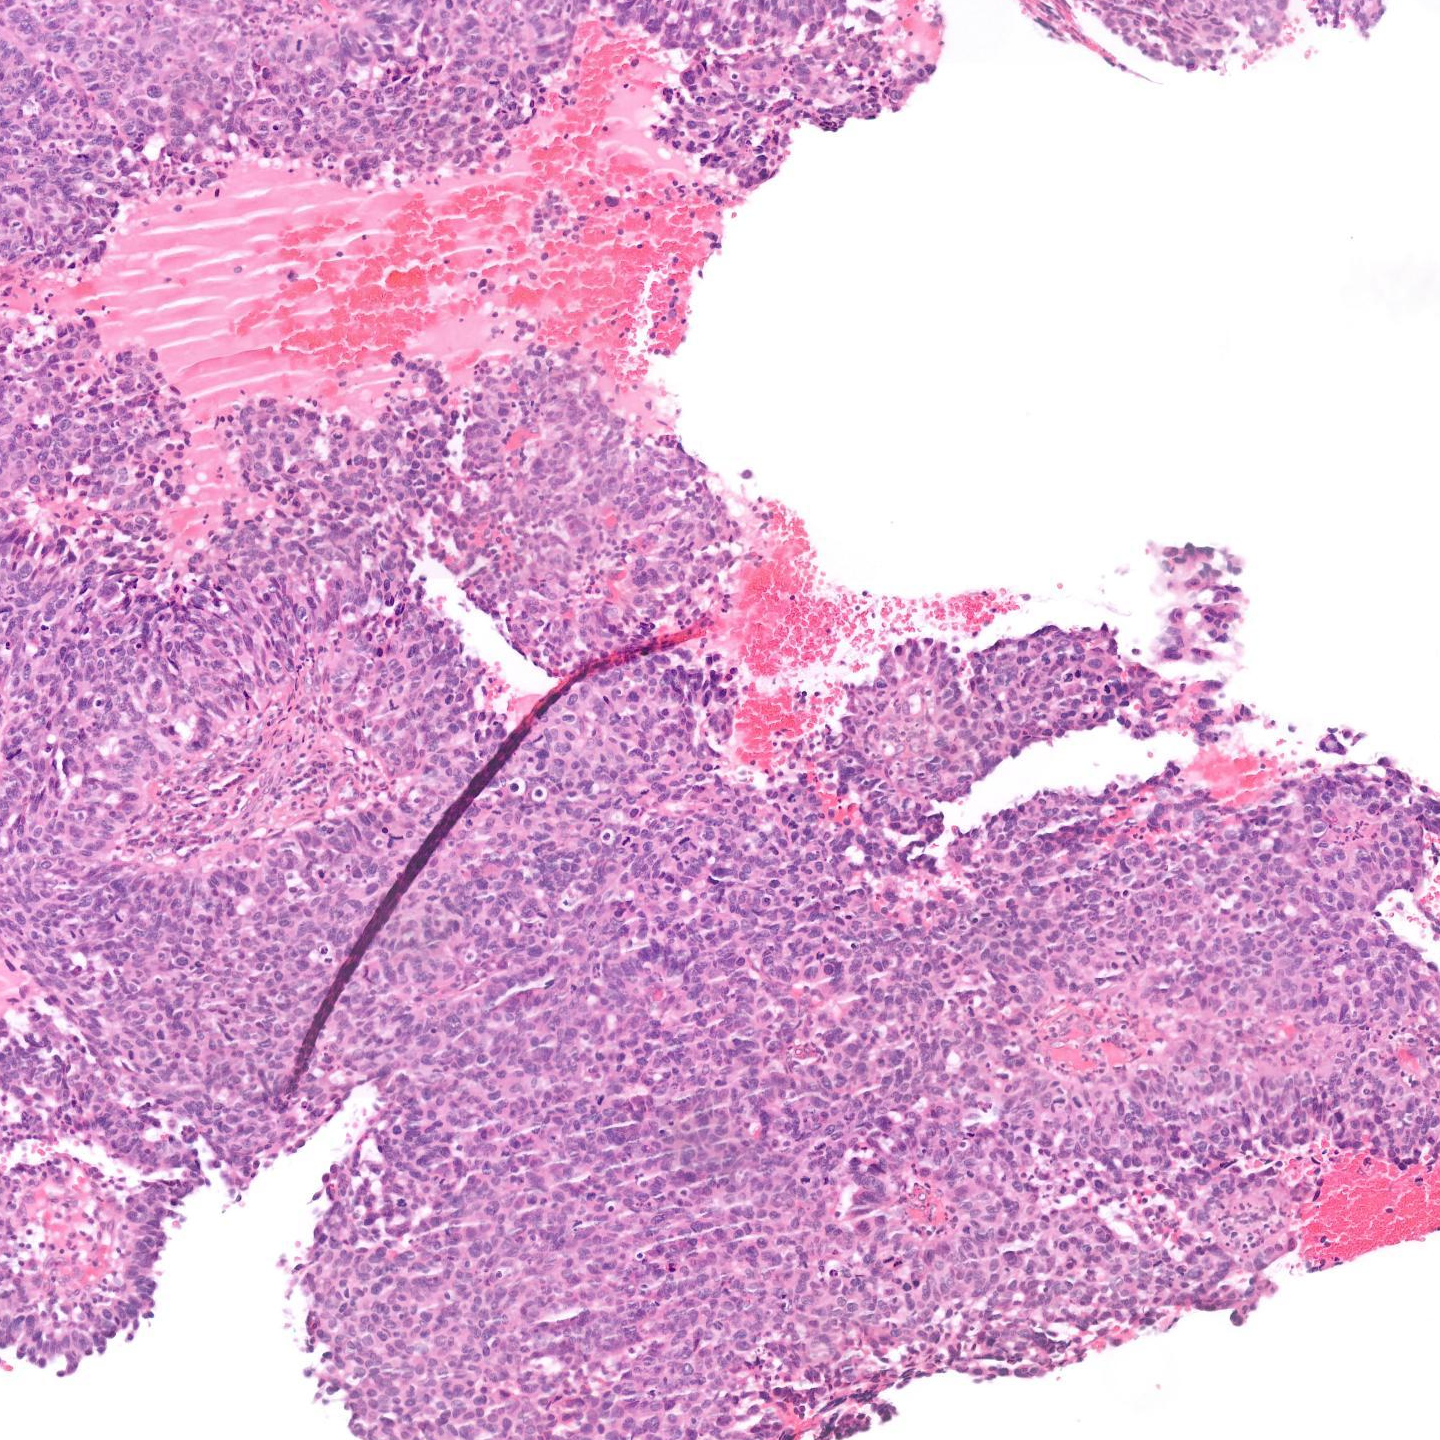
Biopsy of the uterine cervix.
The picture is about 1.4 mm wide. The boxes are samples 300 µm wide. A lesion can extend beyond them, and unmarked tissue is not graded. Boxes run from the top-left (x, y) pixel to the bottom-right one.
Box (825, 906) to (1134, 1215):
Invasive squamous carcinoma.